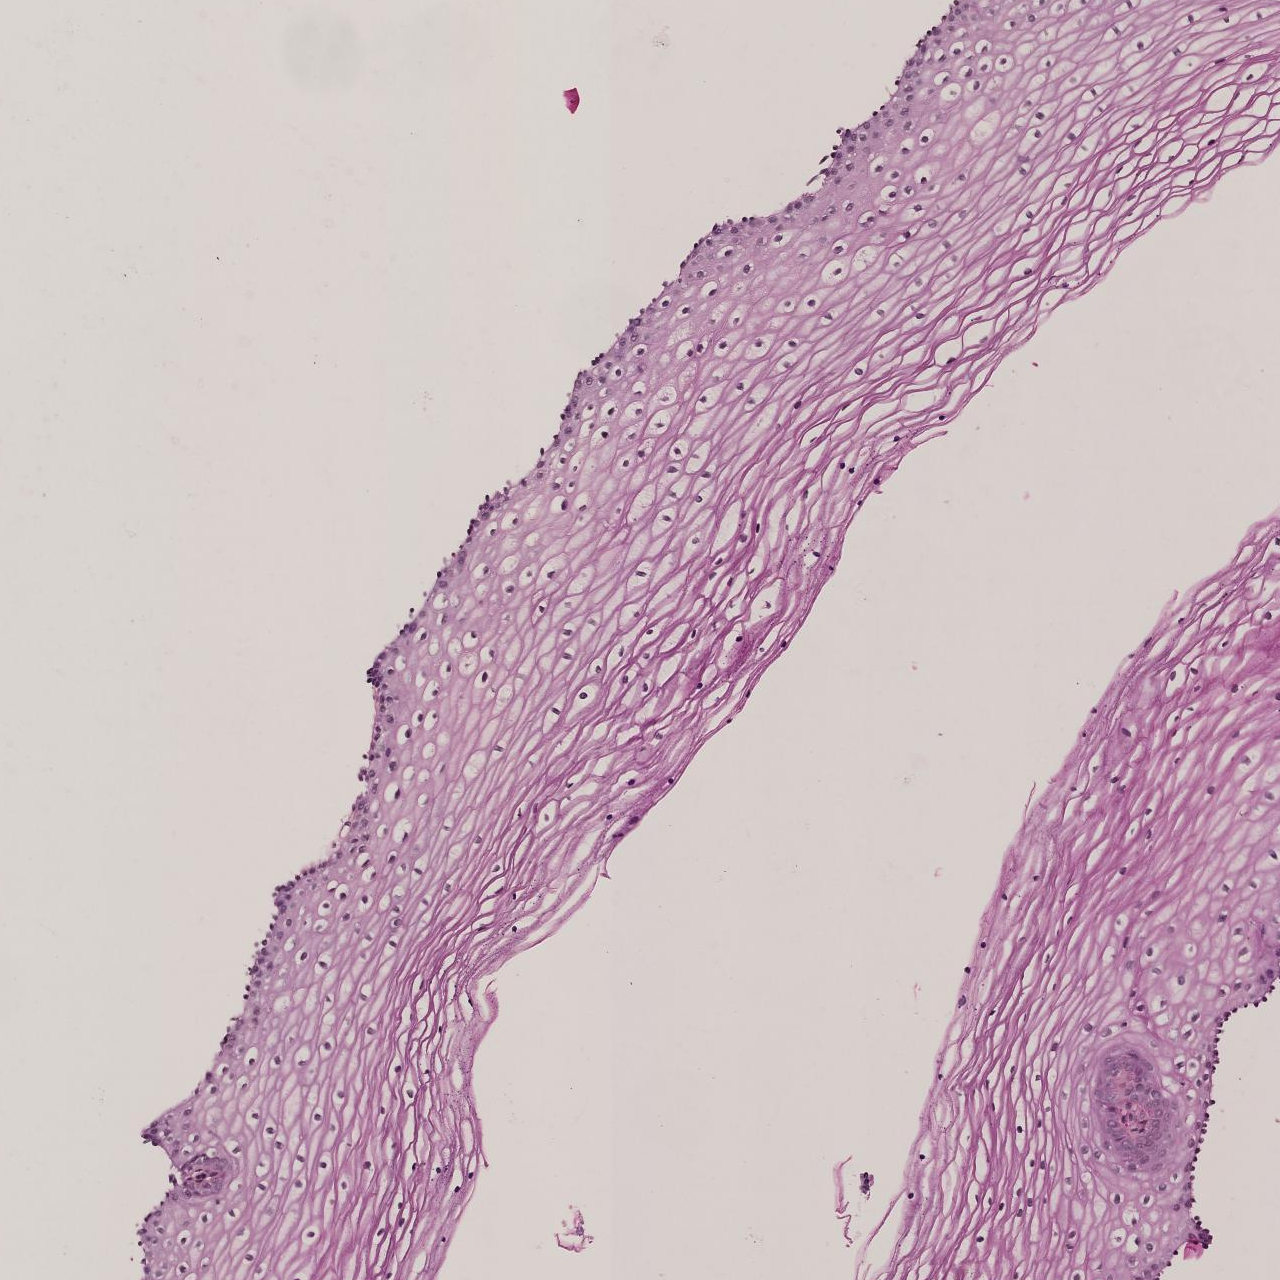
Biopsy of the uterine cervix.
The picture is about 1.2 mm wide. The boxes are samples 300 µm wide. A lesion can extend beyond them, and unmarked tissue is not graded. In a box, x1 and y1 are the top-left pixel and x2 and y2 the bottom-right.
Benign: x1=526 y1=124 x2=858 y2=455; x1=68 y1=870 x2=400 y2=1201